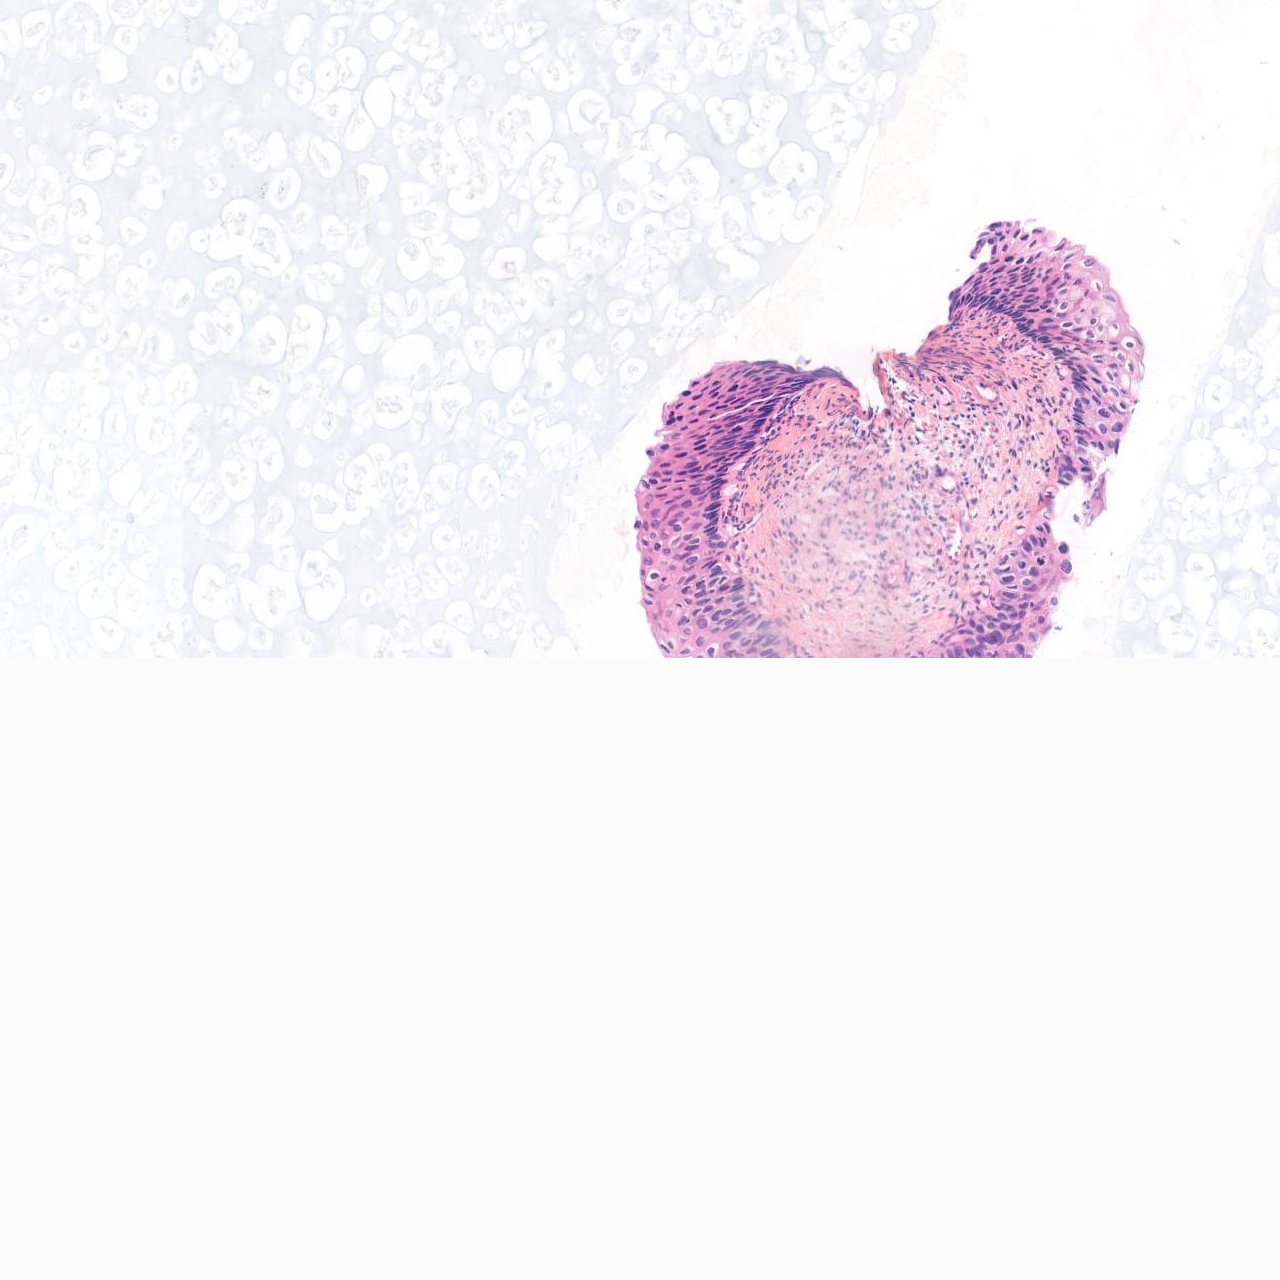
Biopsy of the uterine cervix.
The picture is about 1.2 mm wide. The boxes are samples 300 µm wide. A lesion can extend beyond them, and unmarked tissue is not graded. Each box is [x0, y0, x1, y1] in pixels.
LSIL (low-grade squamous intraepithelial lesion): [622, 556, 932, 866]